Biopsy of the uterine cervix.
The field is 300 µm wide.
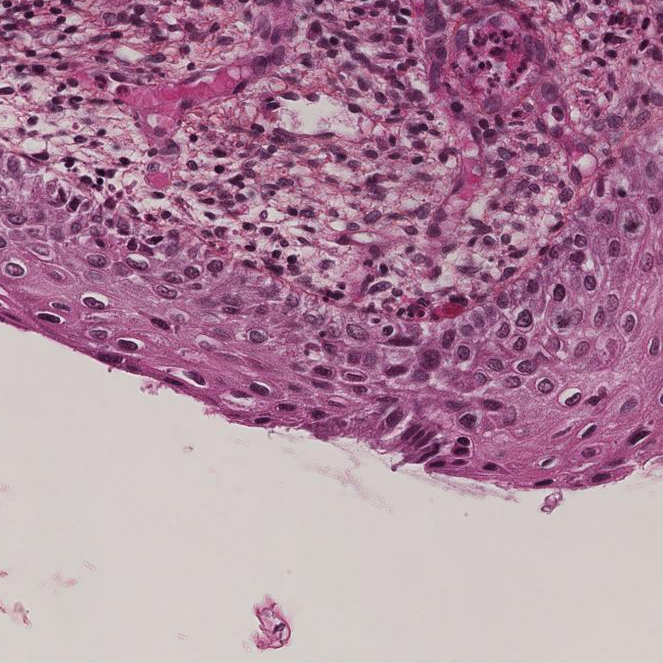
Low-grade squamous intraepithelial lesion.